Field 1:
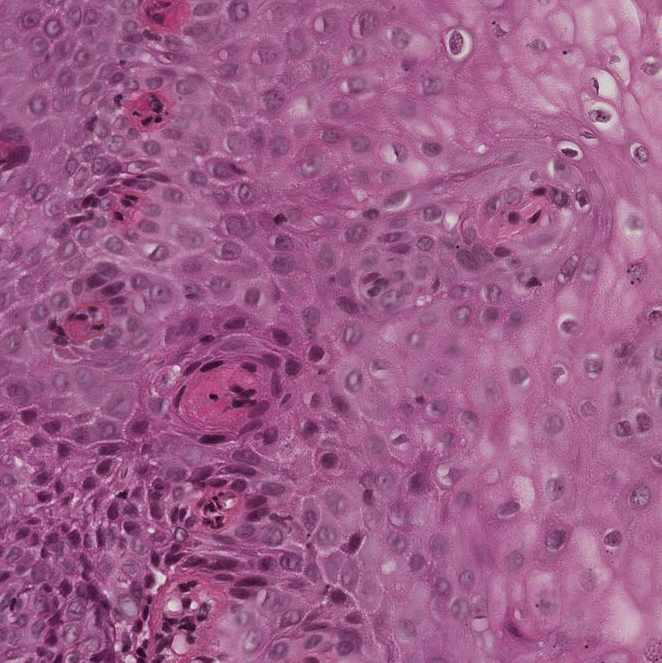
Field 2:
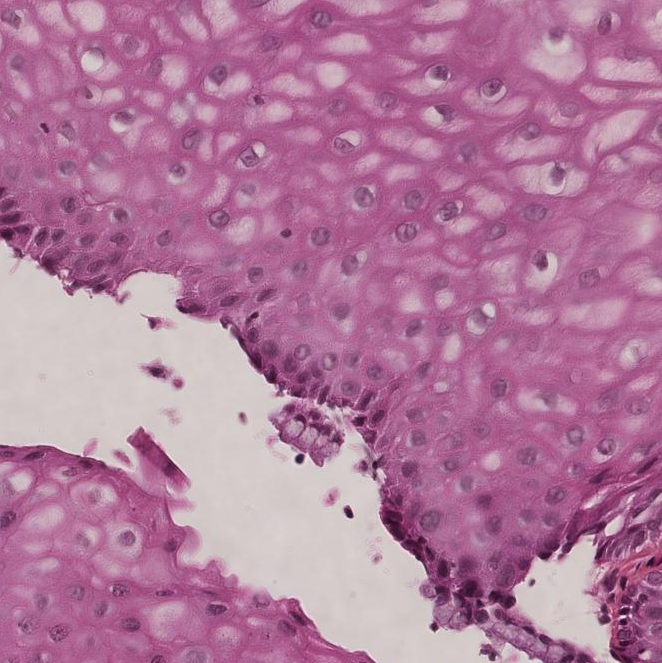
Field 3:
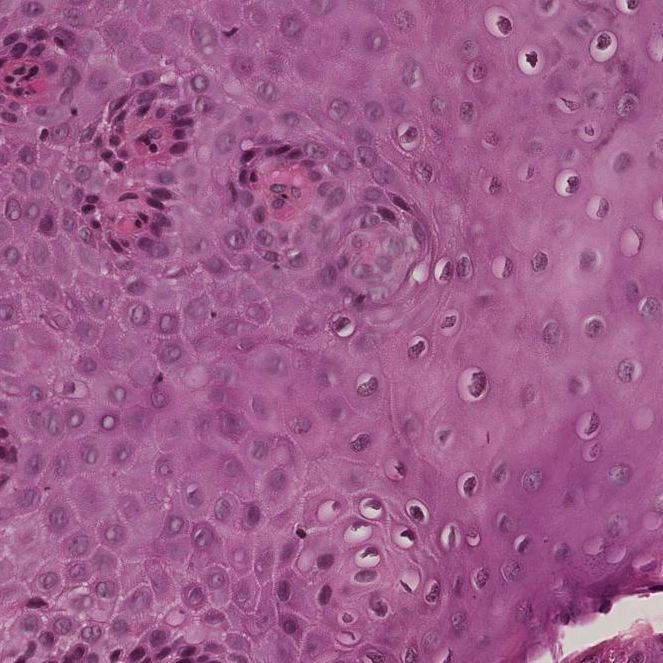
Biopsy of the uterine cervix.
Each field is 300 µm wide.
Field 1: LSIL (low-grade squamous intraepithelial lesion).
Field 2: benign (normal or subnormal).
Field 3: LSIL (low-grade squamous intraepithelial lesion).